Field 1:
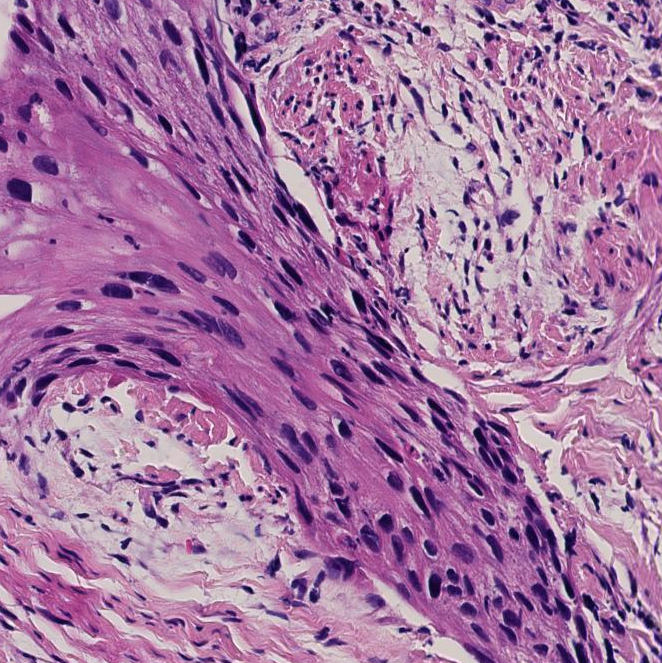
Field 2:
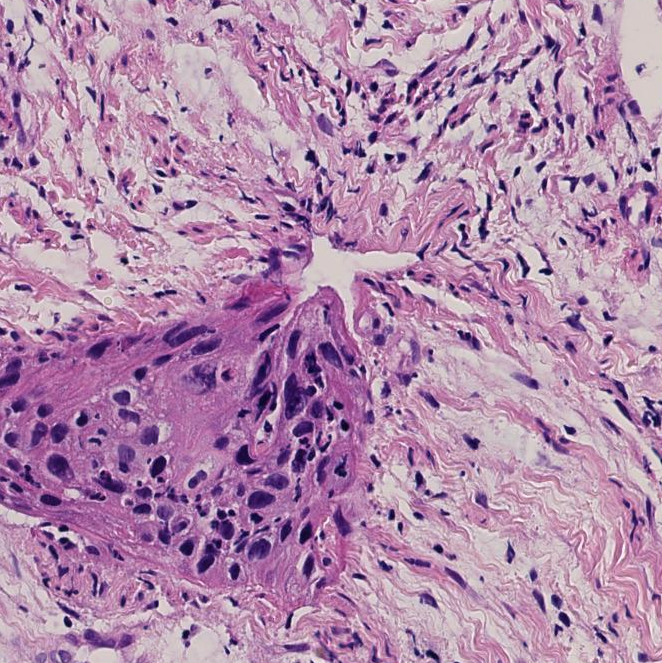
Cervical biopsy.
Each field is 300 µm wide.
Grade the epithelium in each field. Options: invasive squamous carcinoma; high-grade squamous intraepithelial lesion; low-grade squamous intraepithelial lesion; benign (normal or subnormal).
Field 1: invasive squamous carcinoma.
Field 2: invasive squamous carcinoma.